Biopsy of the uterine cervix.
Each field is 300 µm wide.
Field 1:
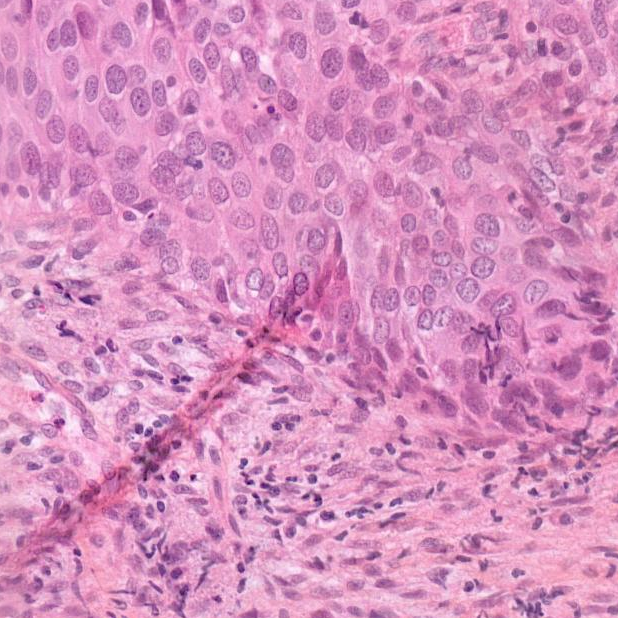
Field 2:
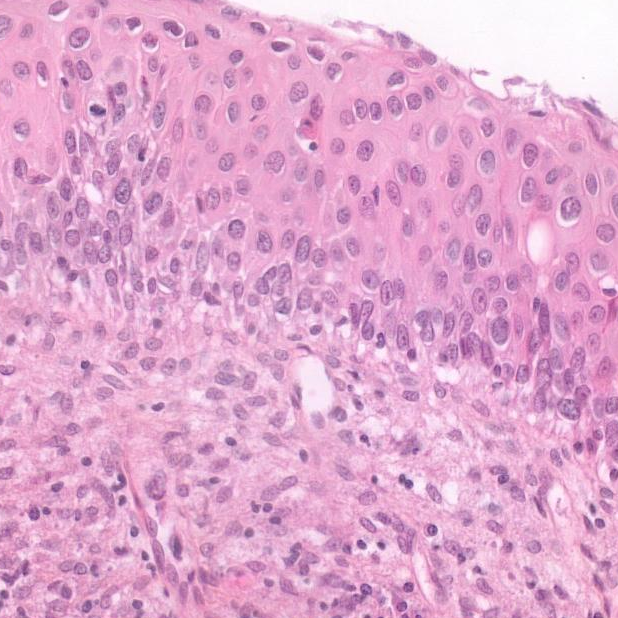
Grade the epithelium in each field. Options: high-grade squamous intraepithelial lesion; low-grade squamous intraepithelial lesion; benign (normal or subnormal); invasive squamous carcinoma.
Field 1: high-grade squamous intraepithelial lesion.
Field 2: high-grade squamous intraepithelial lesion.